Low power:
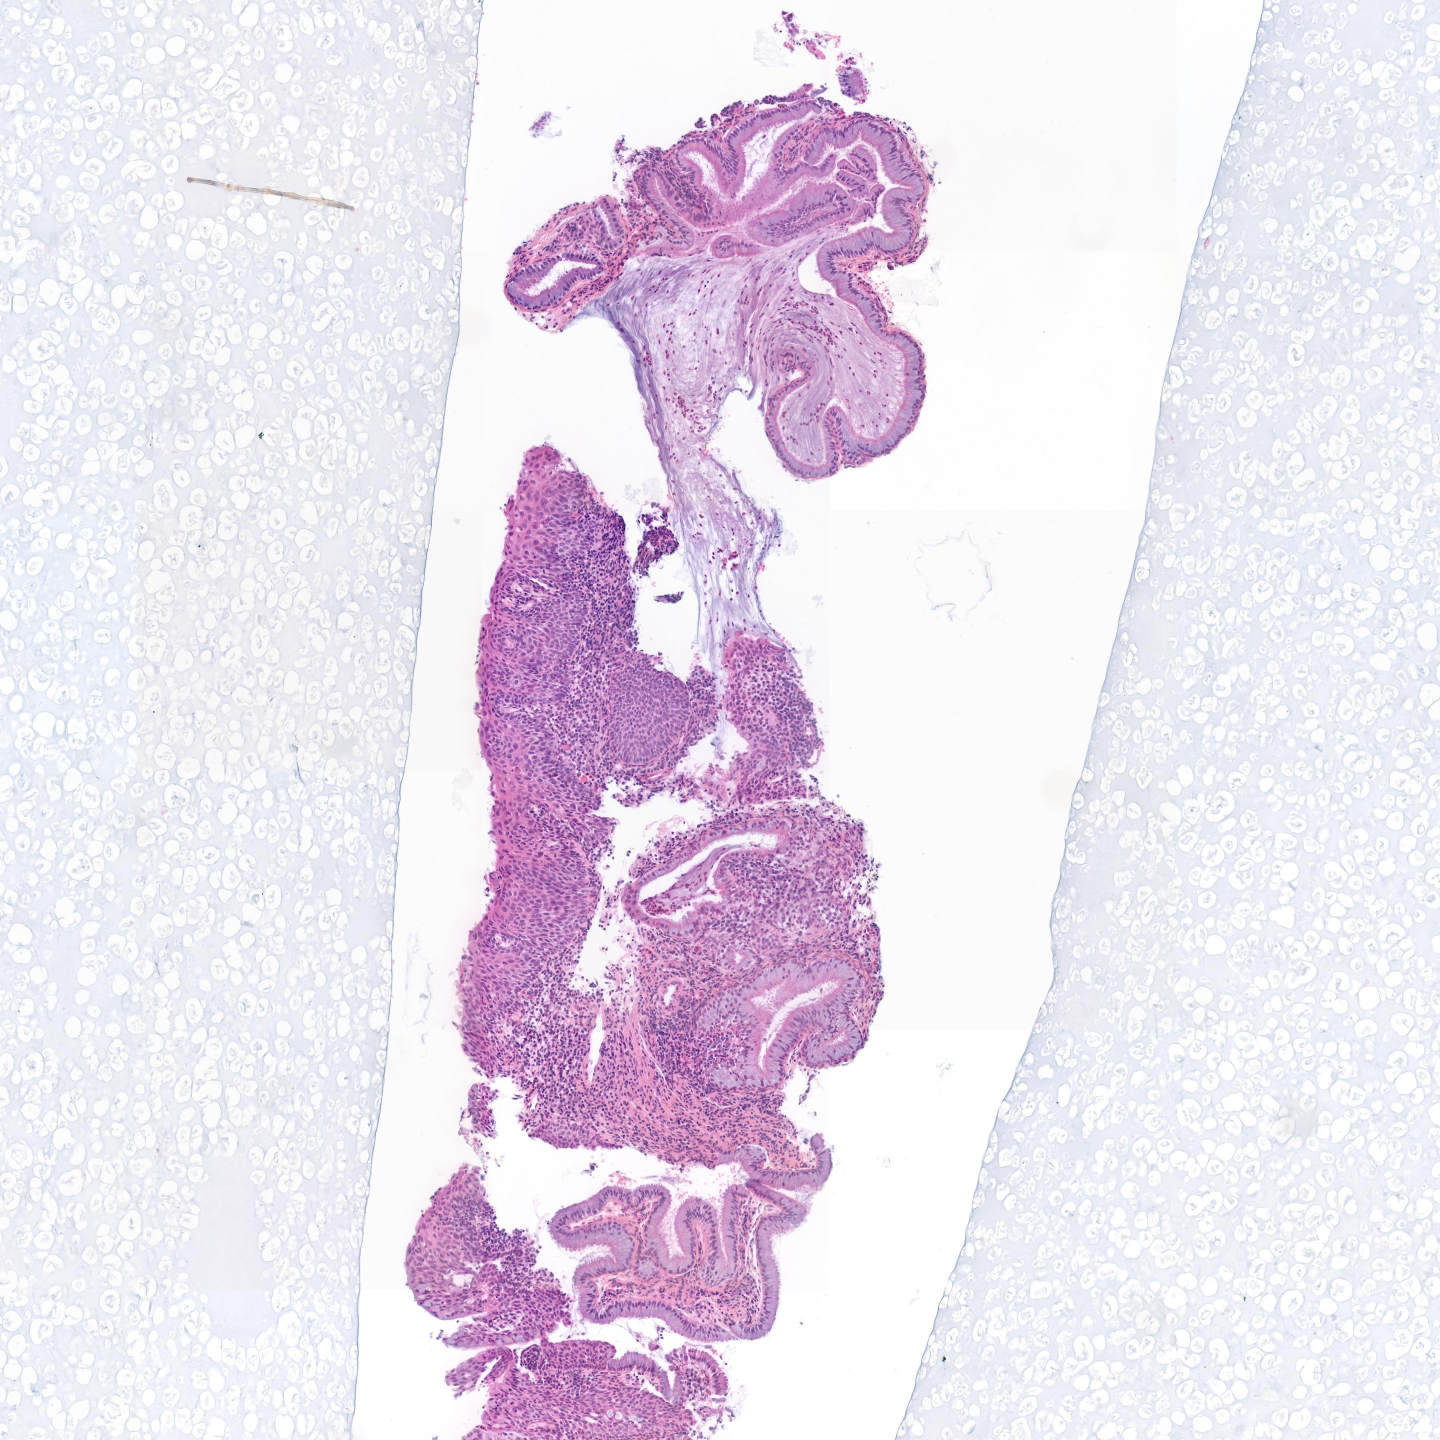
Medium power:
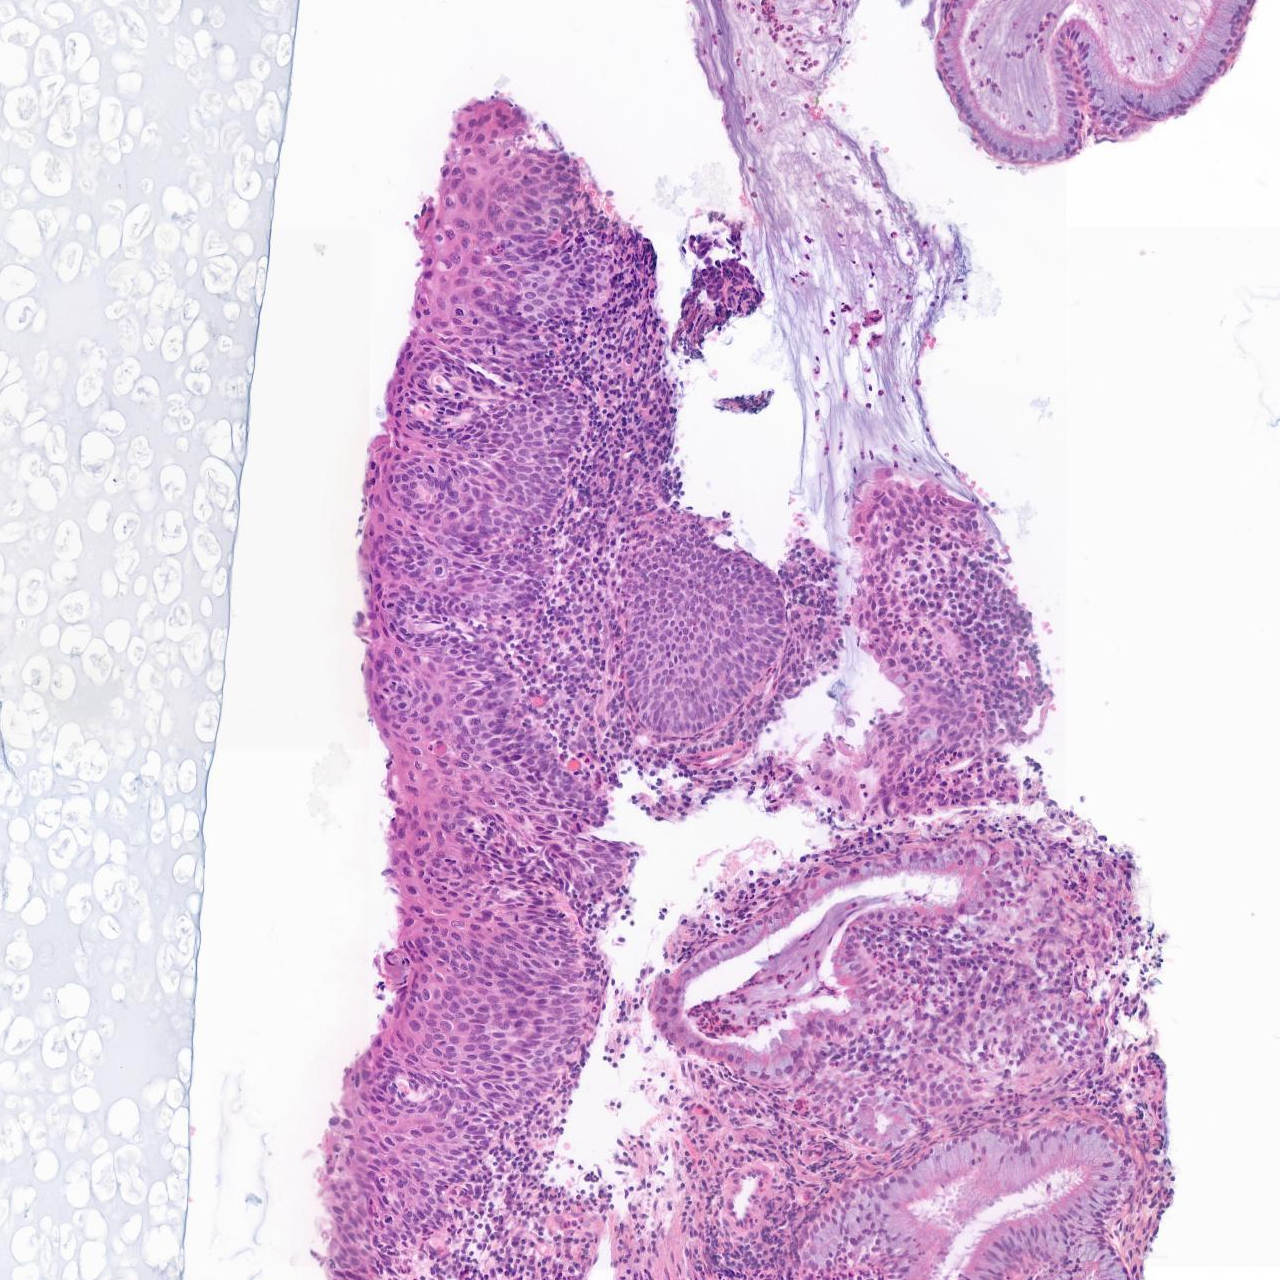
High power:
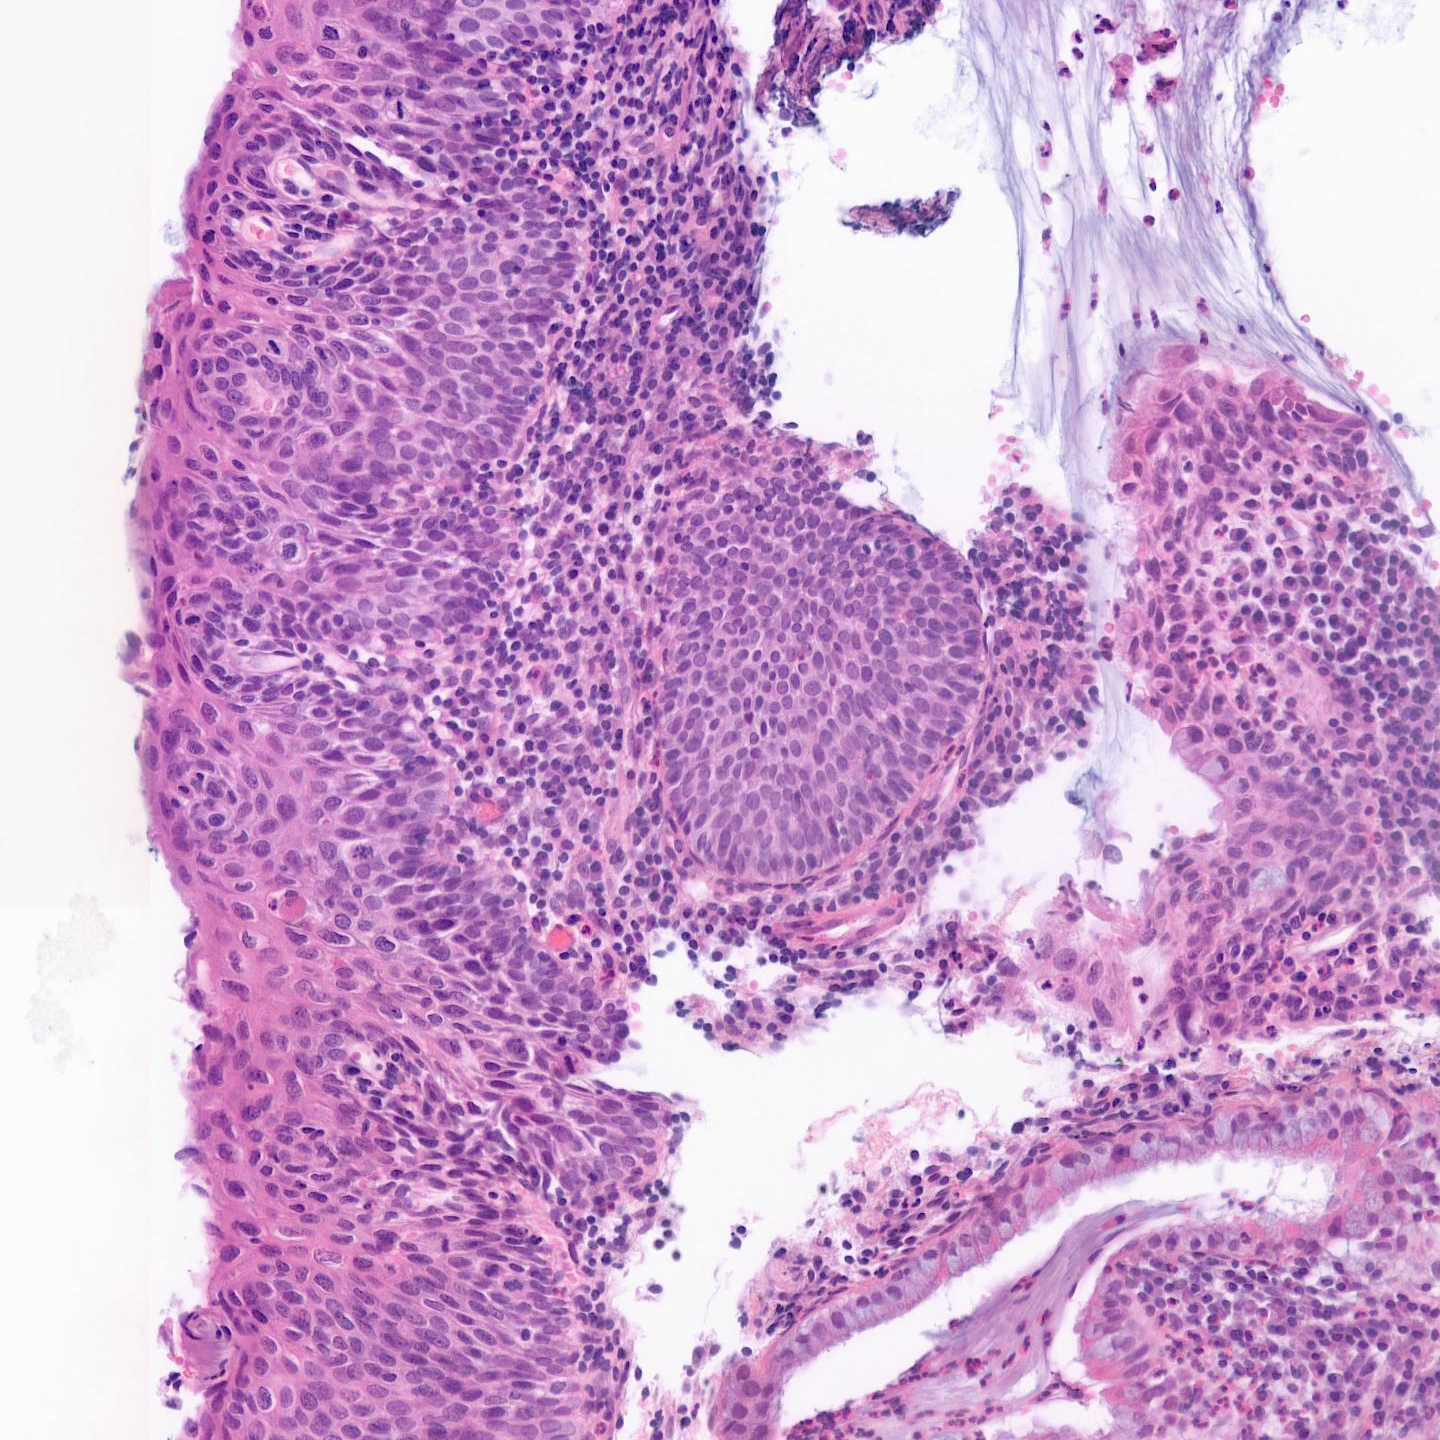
Biopsy of the uterine cervix.
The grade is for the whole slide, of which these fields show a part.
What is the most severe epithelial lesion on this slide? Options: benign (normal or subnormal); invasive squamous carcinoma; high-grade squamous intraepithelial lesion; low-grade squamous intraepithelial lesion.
High-grade squamous intraepithelial lesion.